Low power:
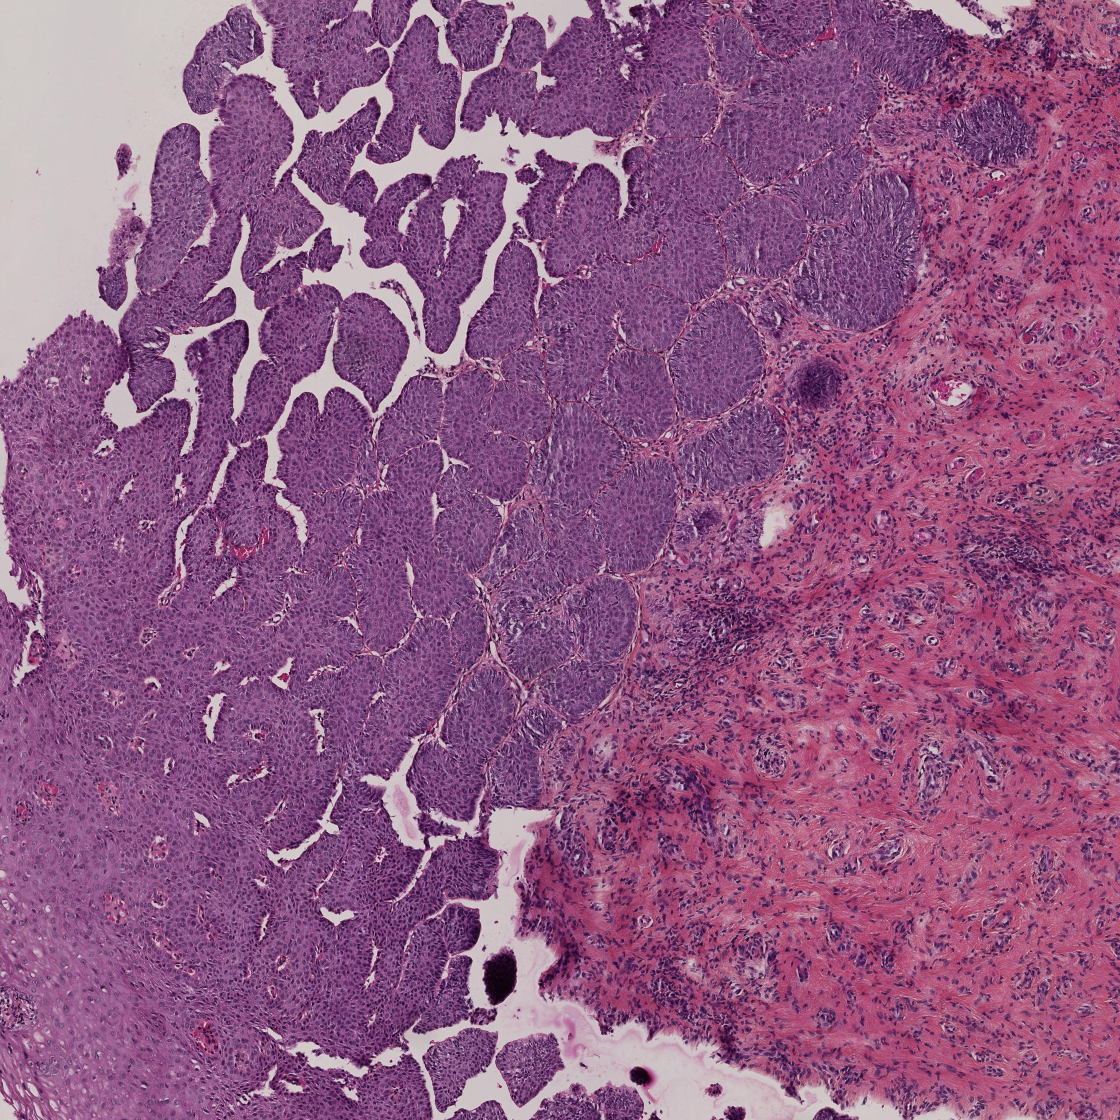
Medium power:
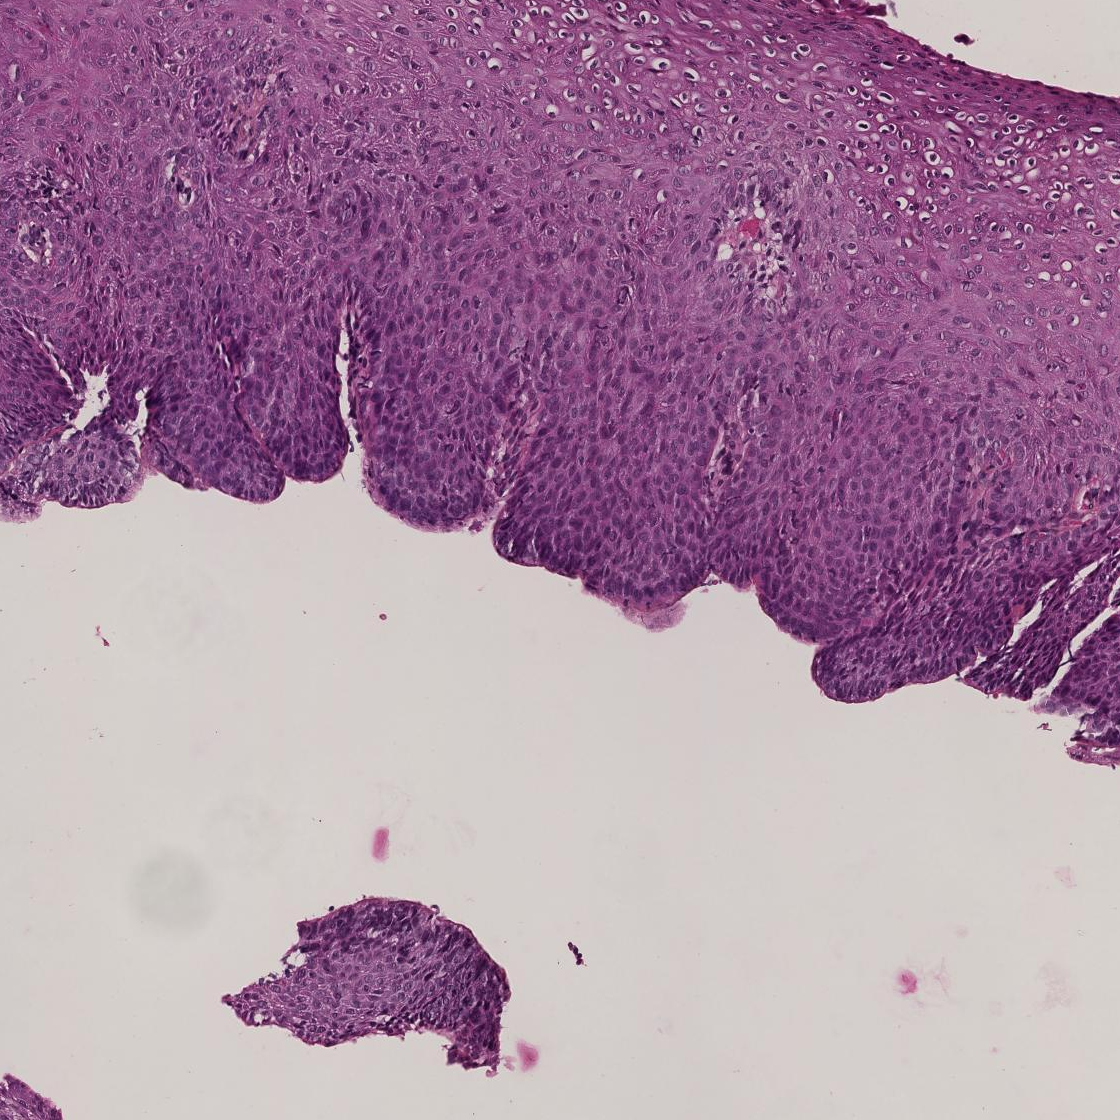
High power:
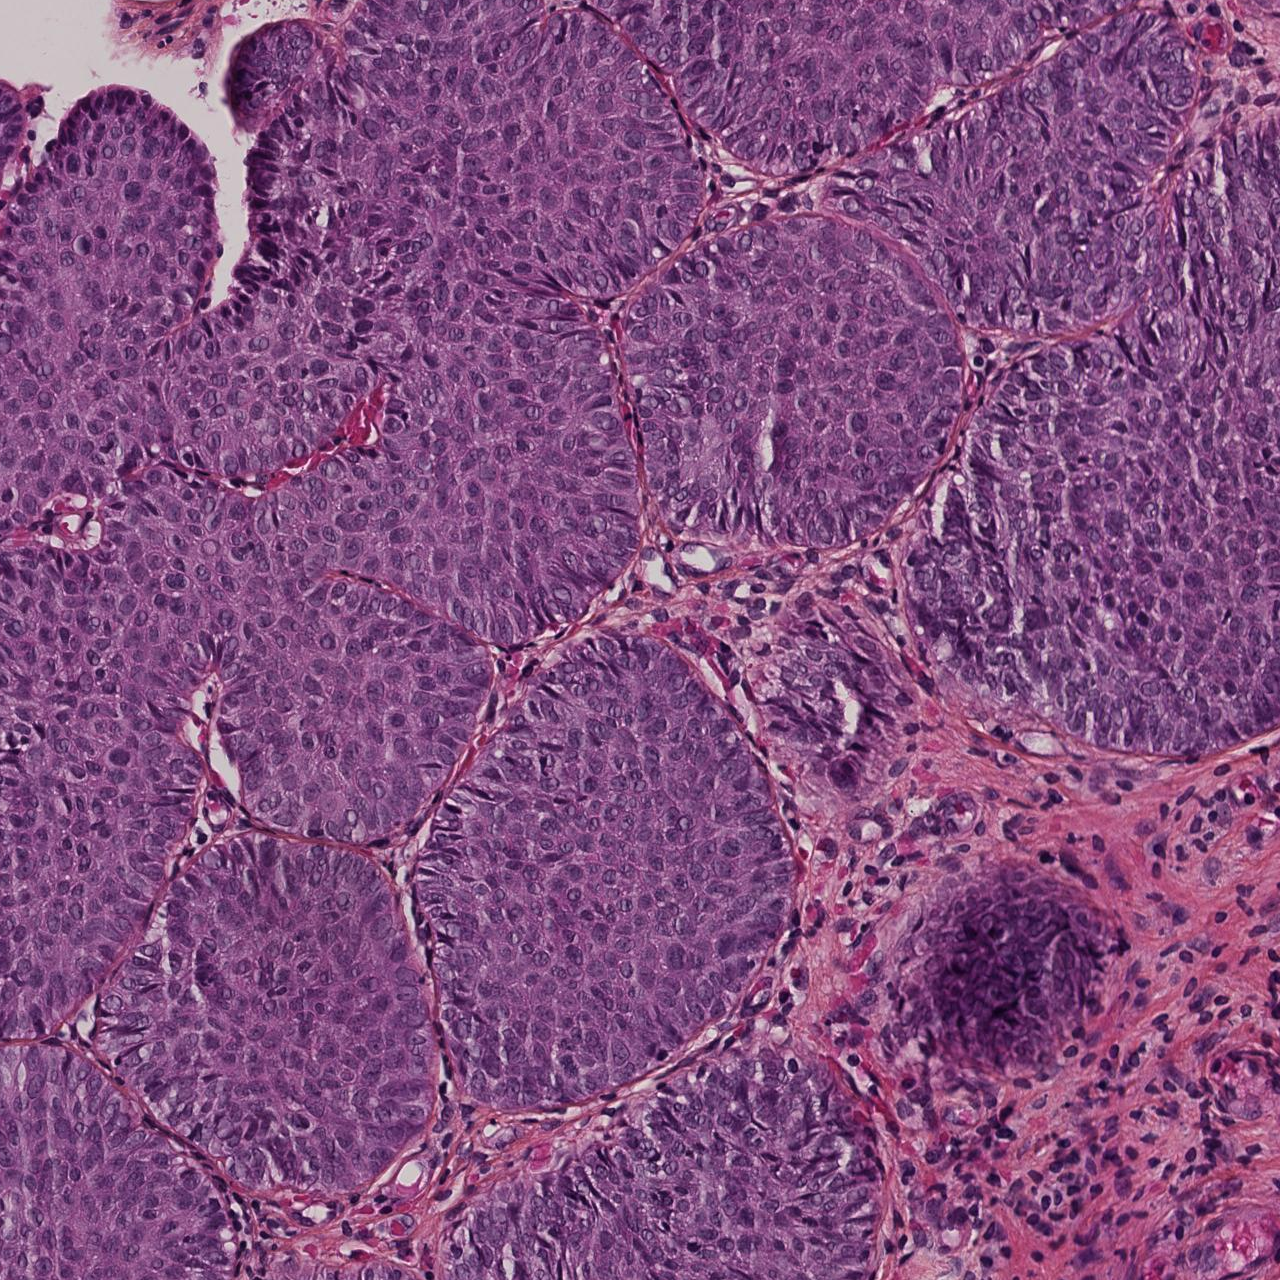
Biopsy of the uterine cervix.
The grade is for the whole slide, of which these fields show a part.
High-grade squamous intraepithelial lesion.